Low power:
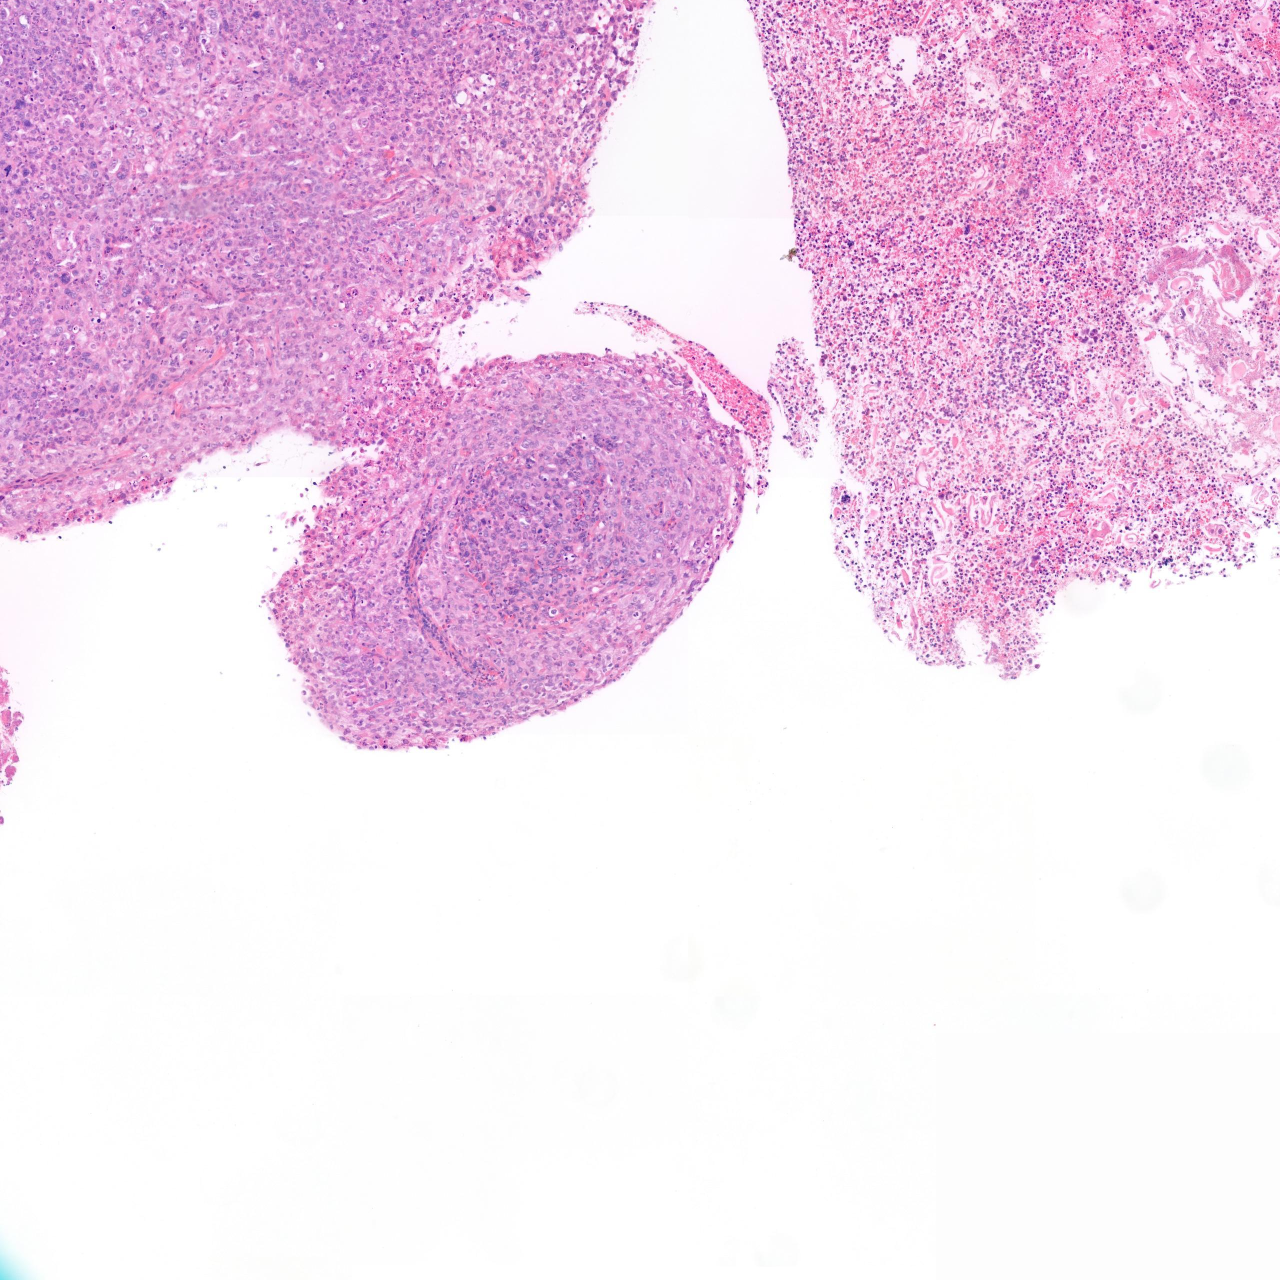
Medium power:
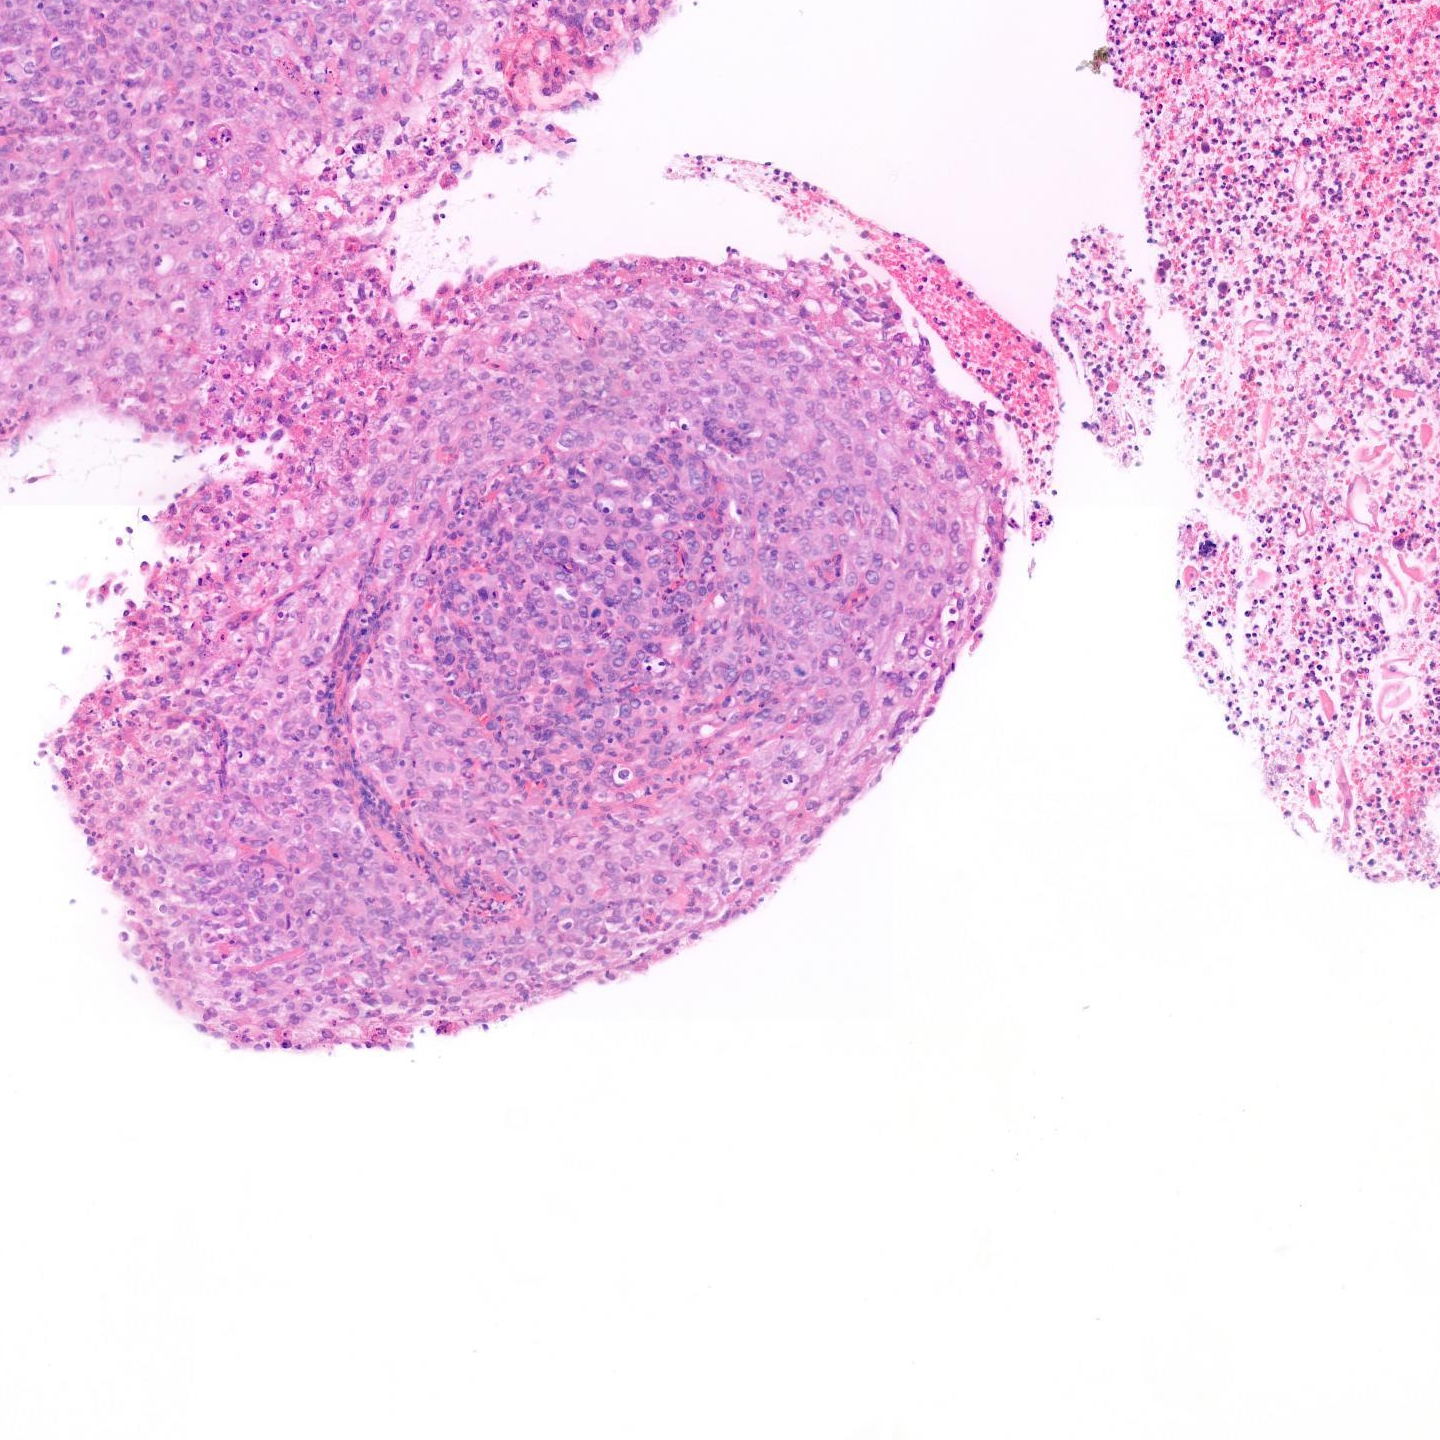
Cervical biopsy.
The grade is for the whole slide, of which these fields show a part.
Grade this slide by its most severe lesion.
Invasive cancer (squamous carcinoma).